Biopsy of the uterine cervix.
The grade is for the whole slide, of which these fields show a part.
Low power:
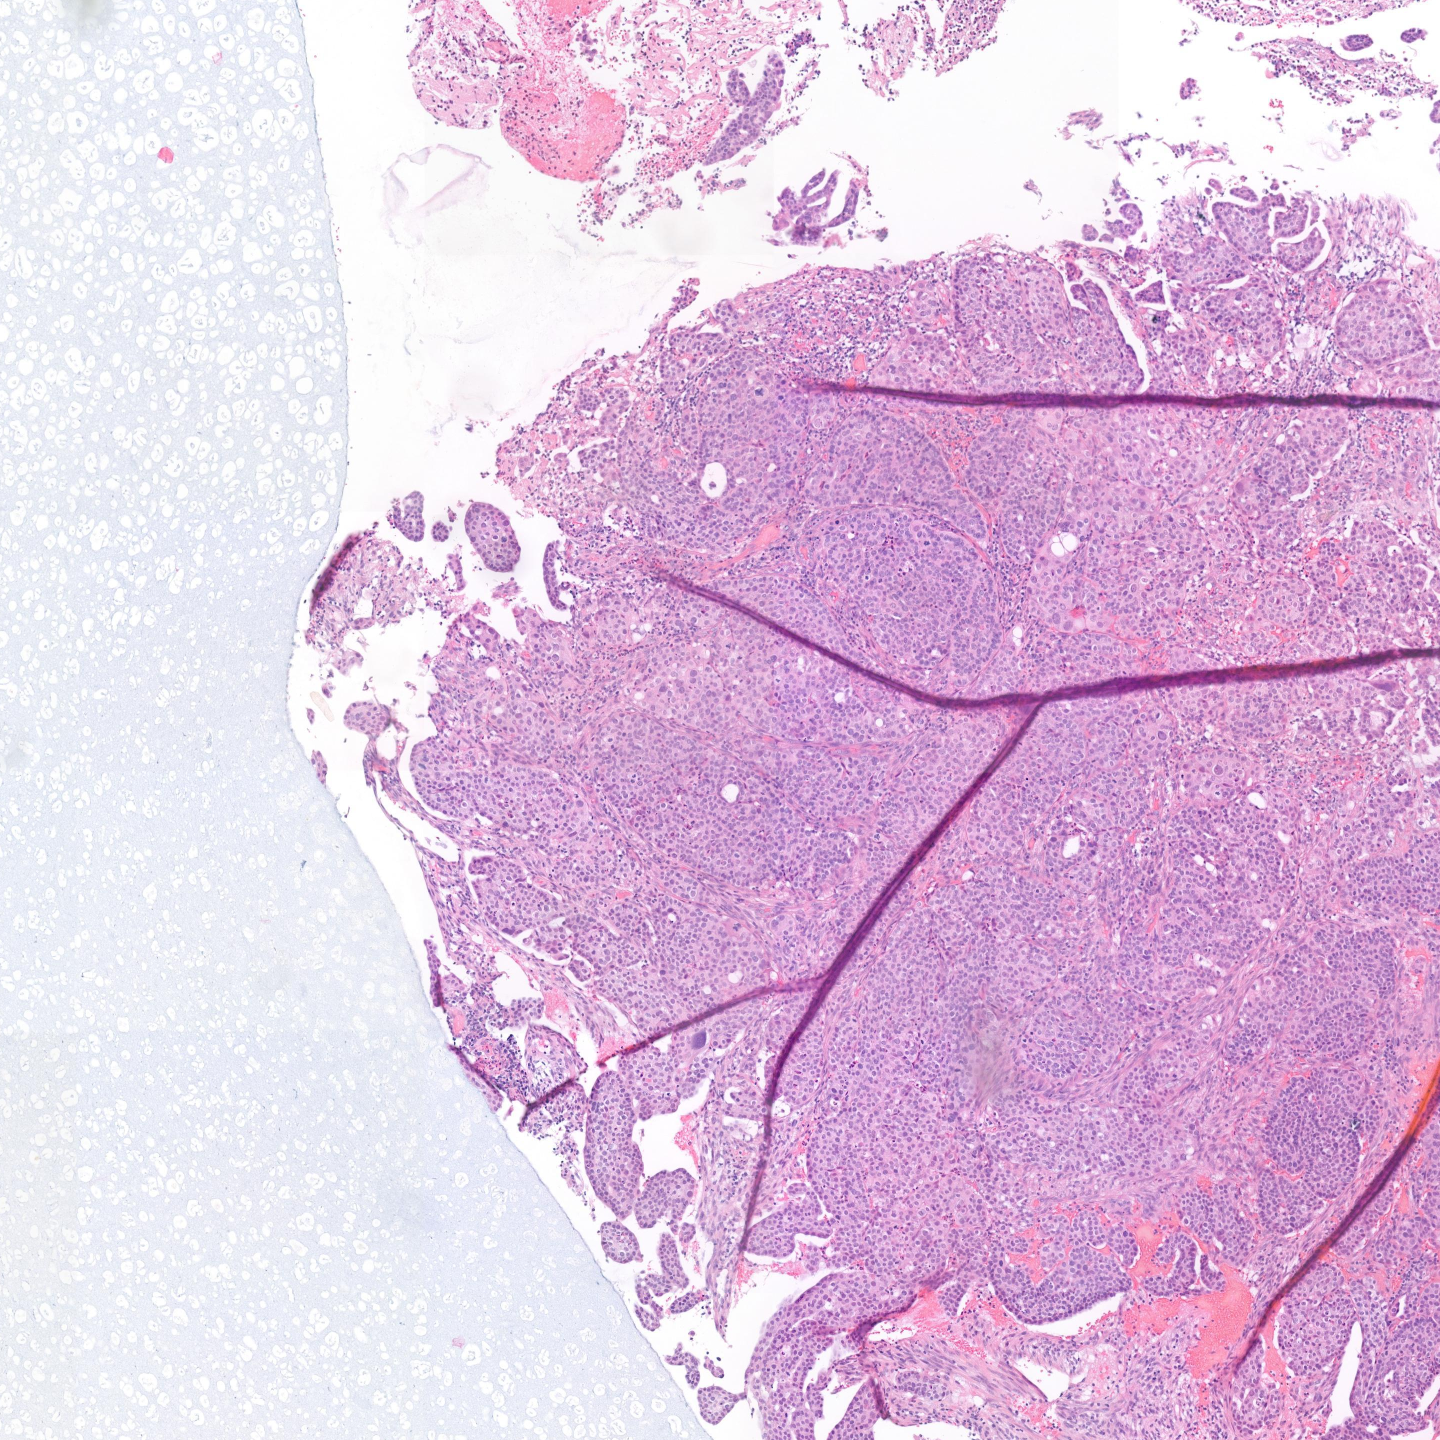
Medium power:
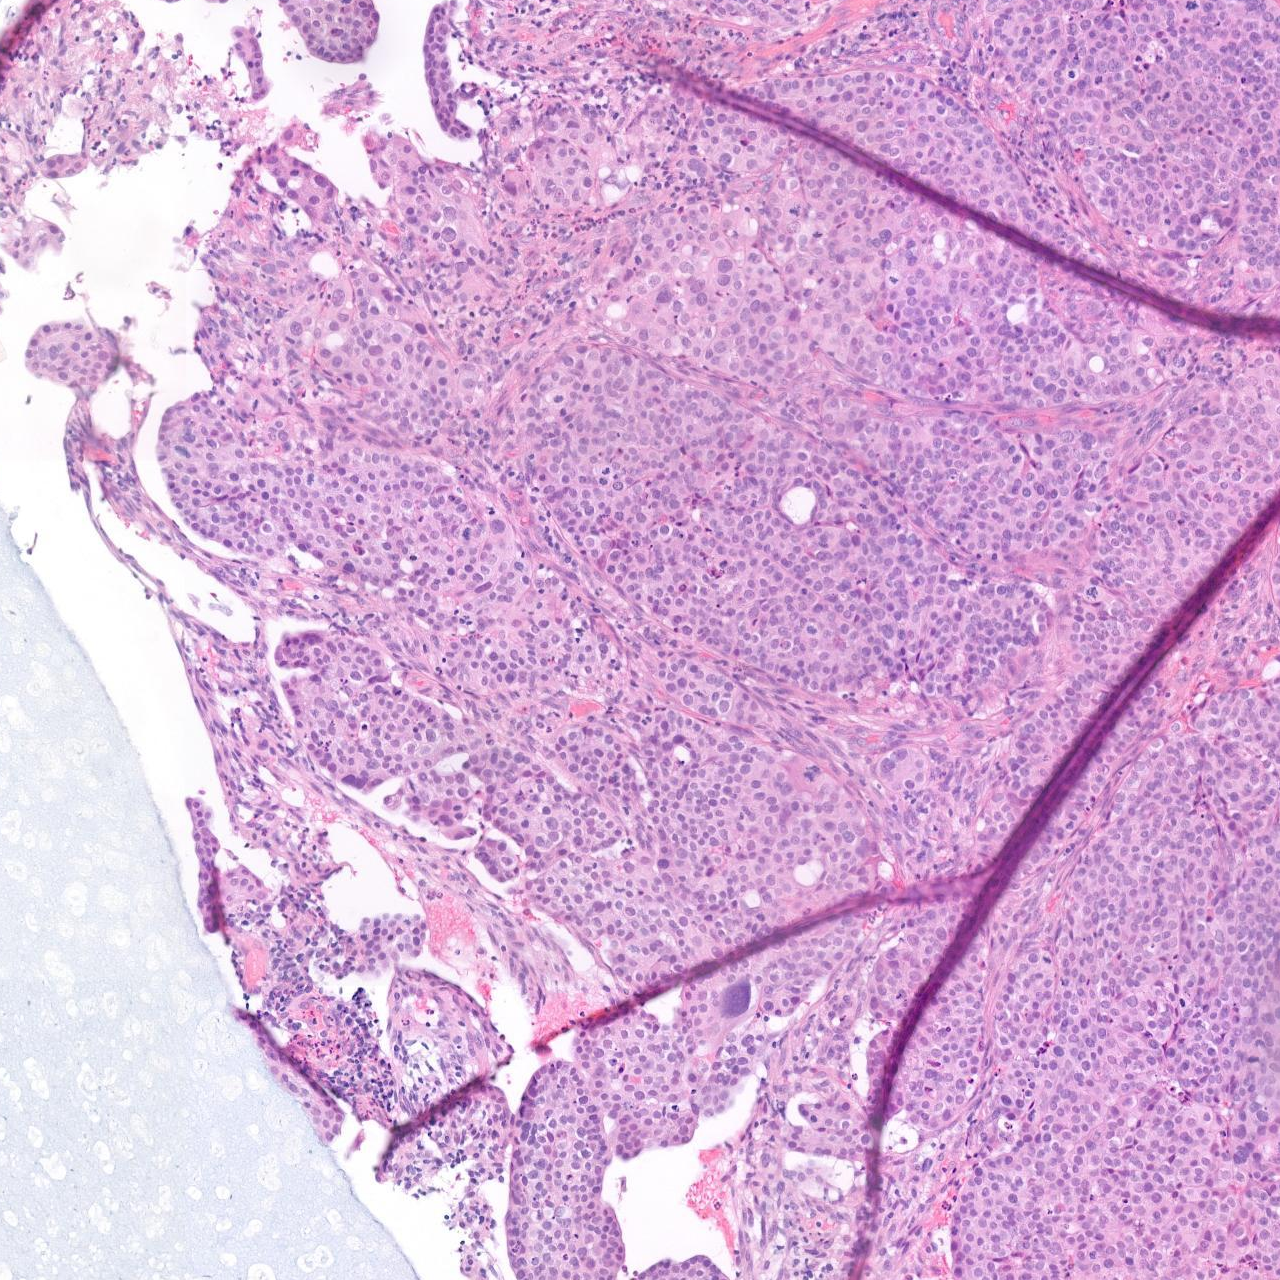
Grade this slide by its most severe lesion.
Slide grade: invasive squamous carcinoma.